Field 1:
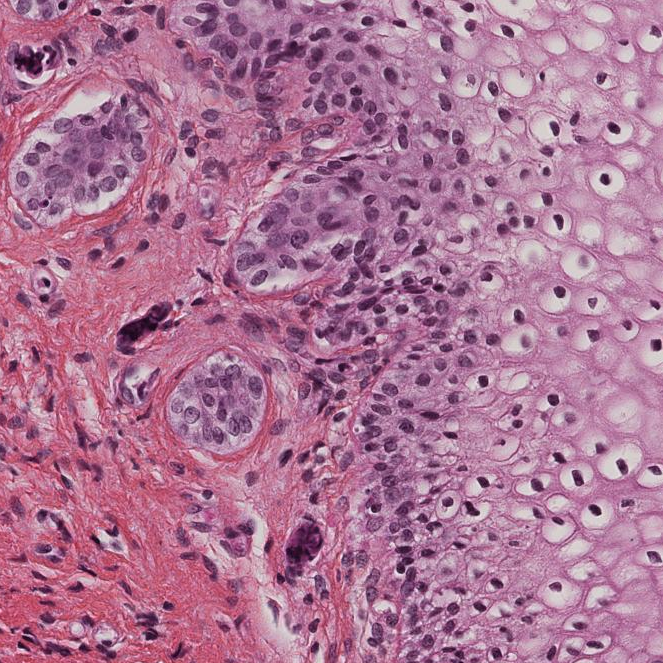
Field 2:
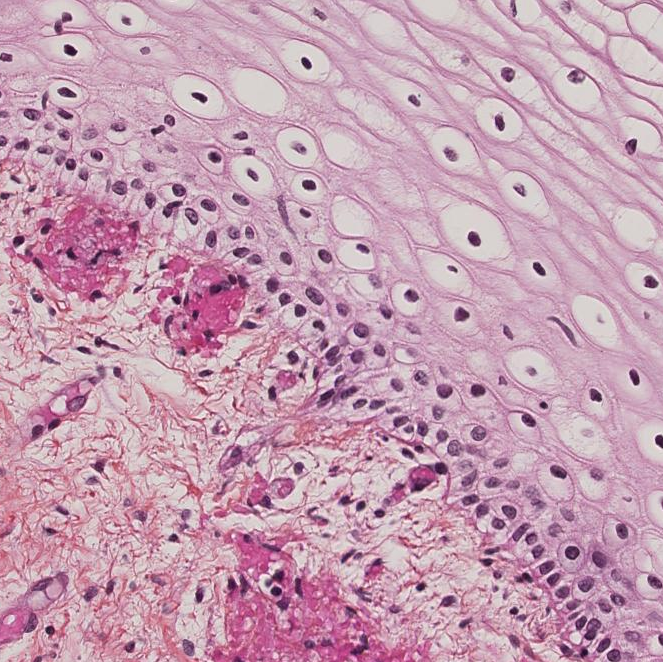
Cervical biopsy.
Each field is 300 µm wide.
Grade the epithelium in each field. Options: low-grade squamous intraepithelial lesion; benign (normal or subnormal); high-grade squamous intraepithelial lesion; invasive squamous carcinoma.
Field 1: benign (normal or subnormal).
Field 2: benign (normal or subnormal).